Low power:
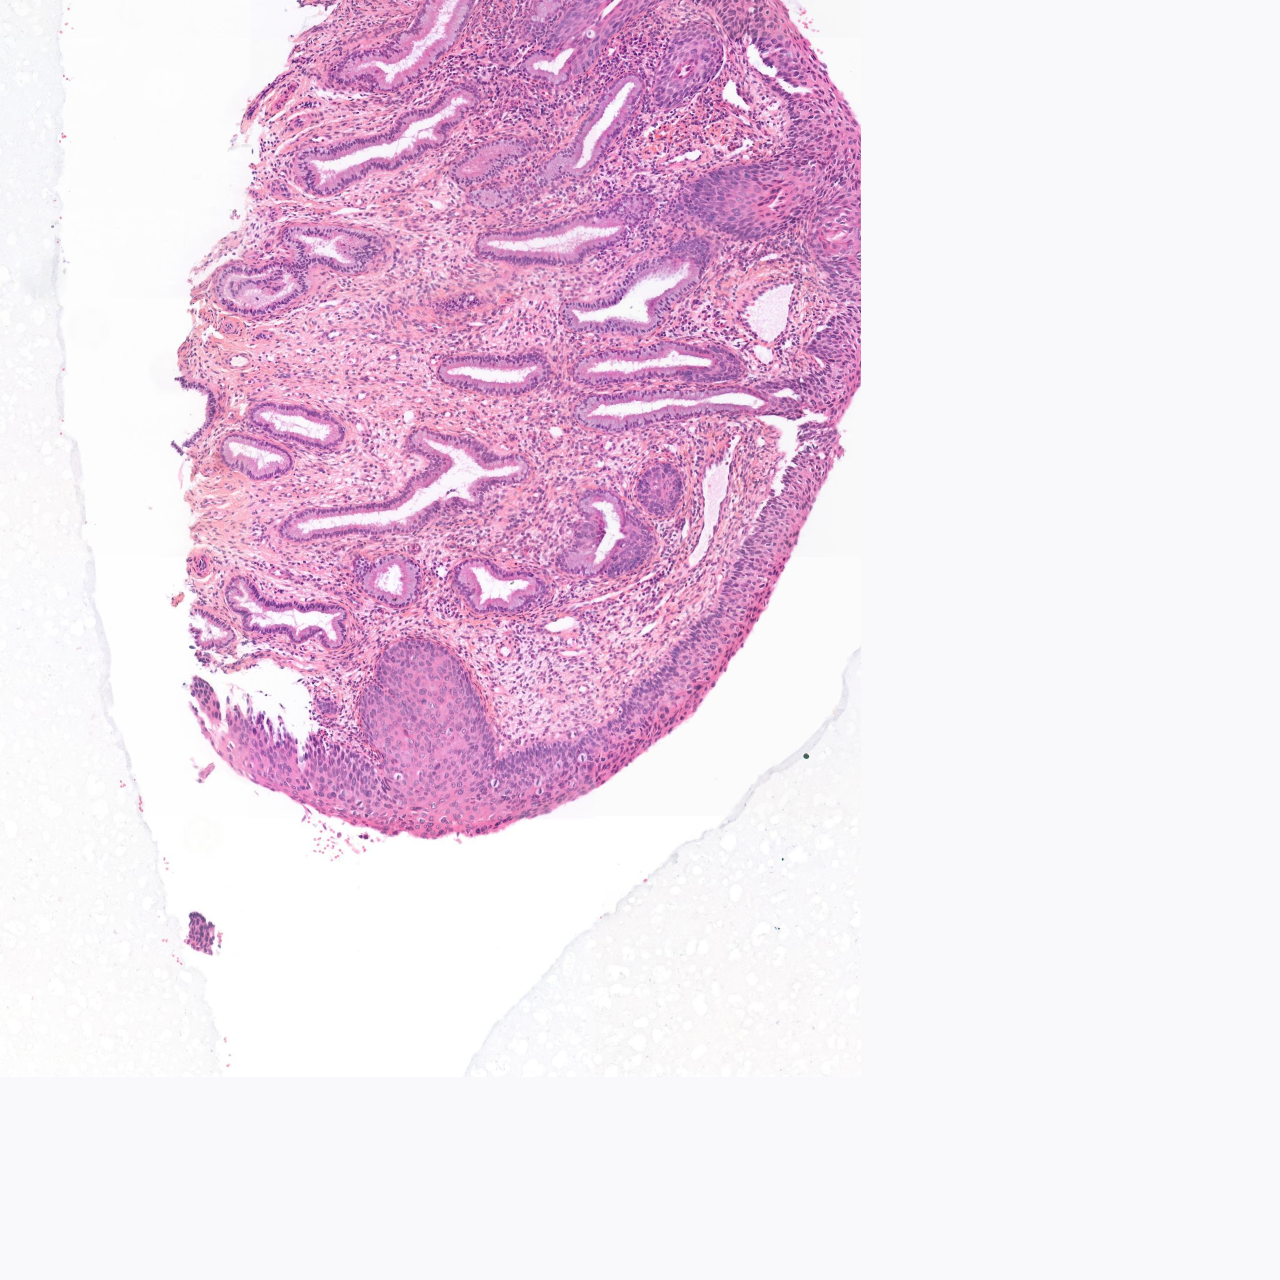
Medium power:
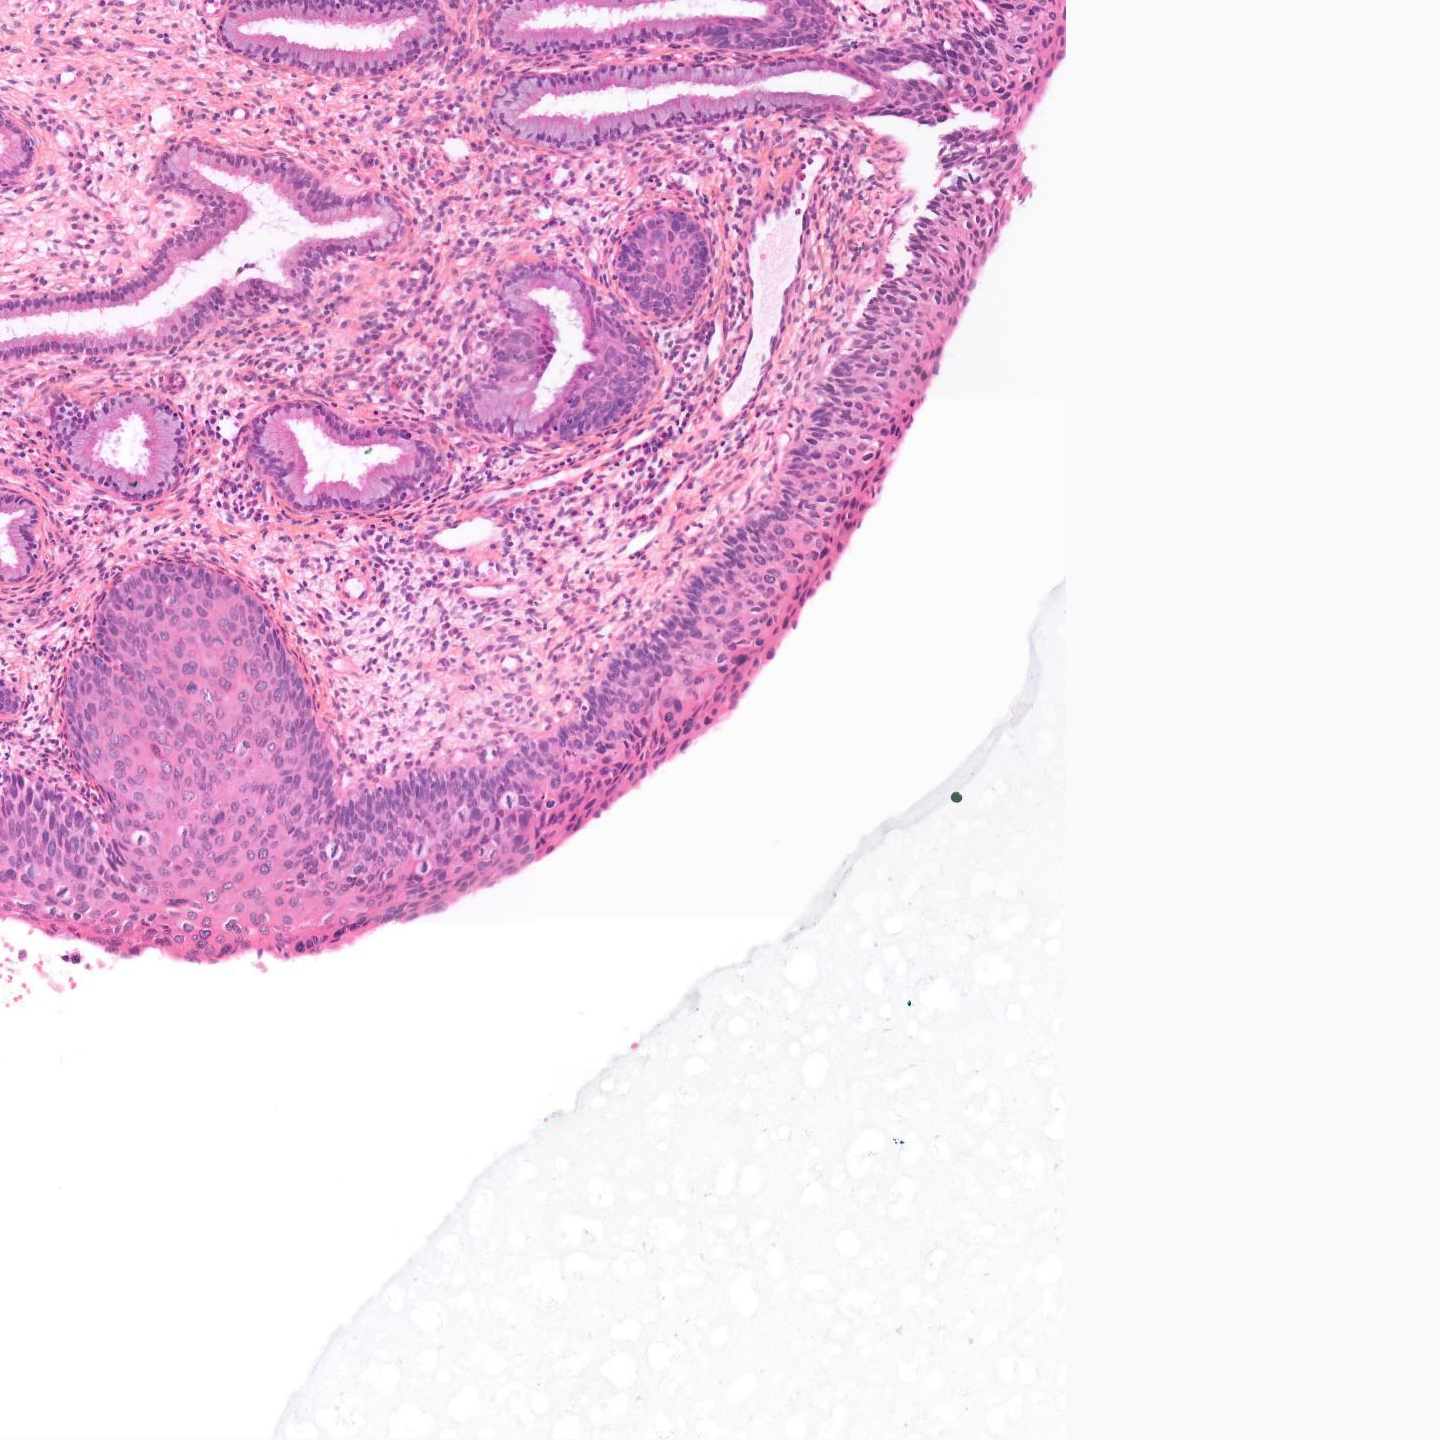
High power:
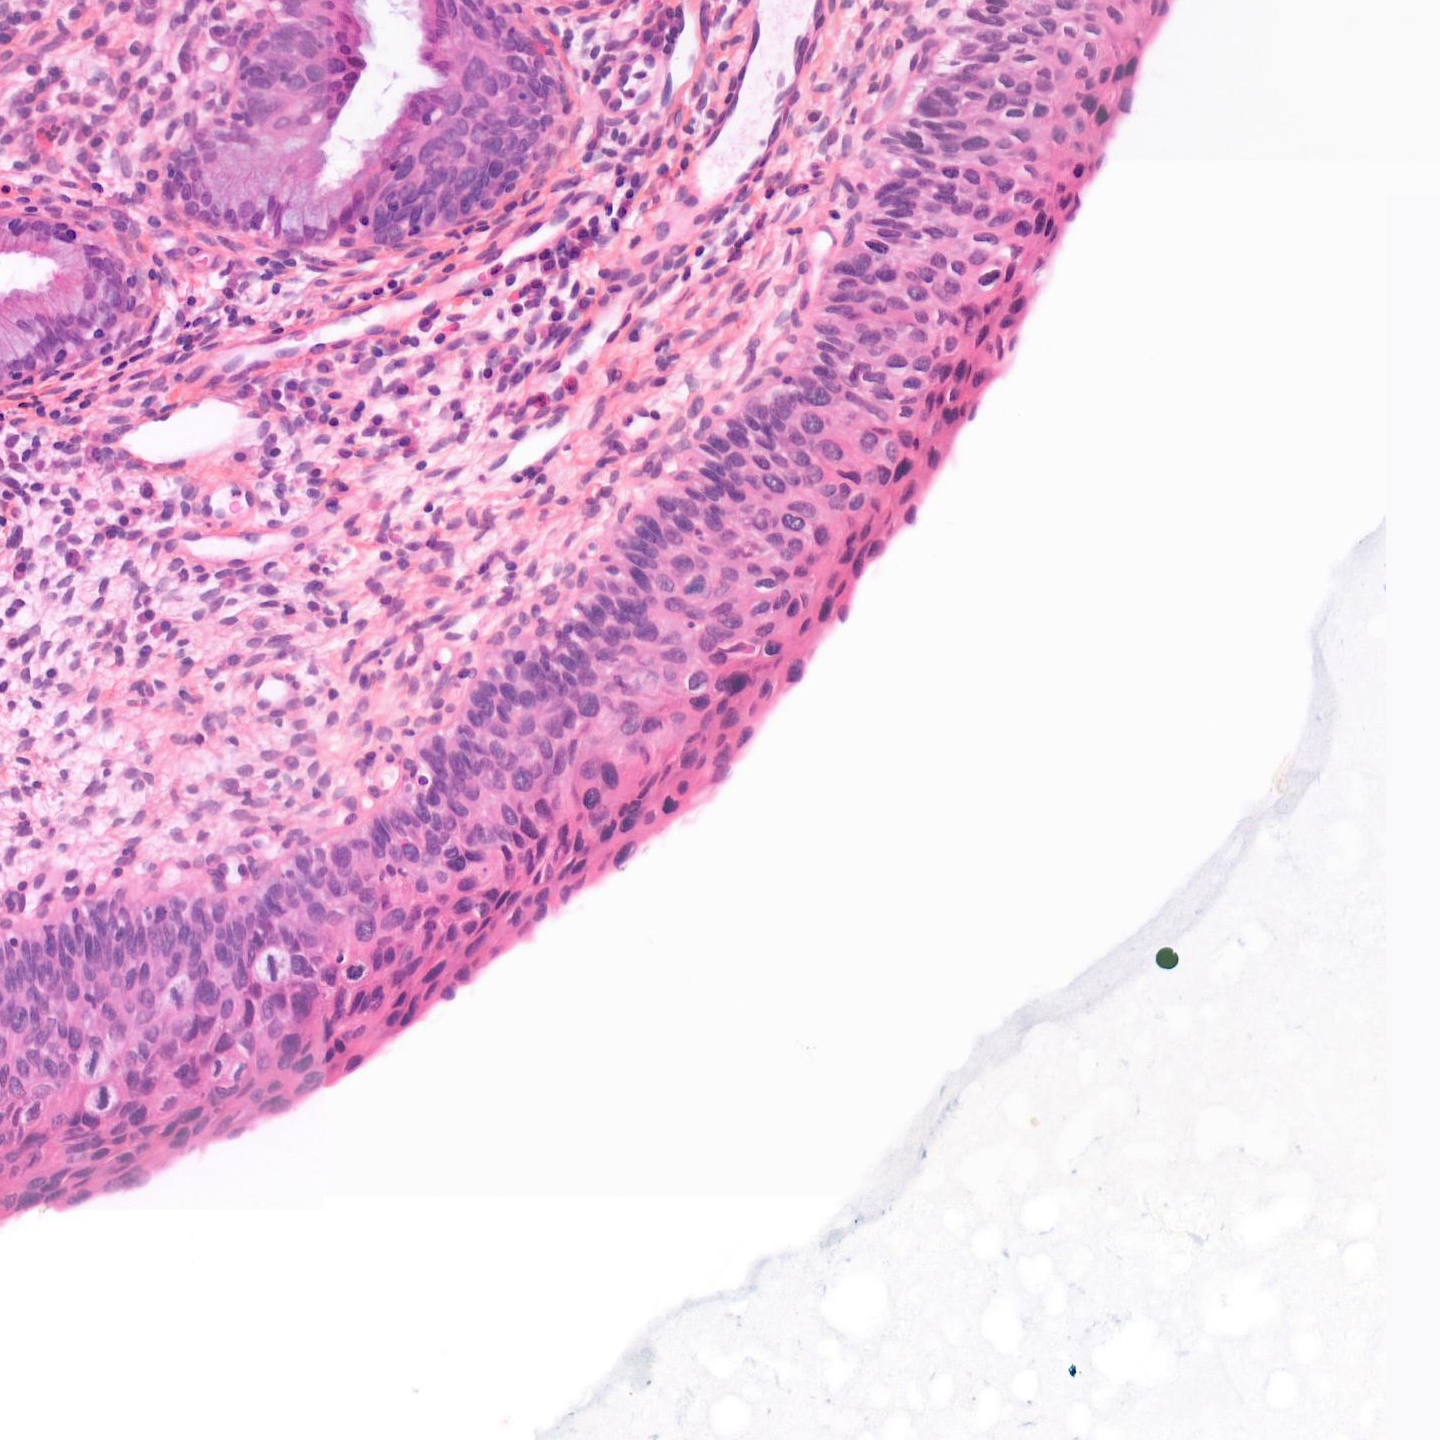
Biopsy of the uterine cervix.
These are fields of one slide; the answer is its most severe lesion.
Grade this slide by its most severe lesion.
Slide grade: HSIL (high-grade squamous intraepithelial lesion).